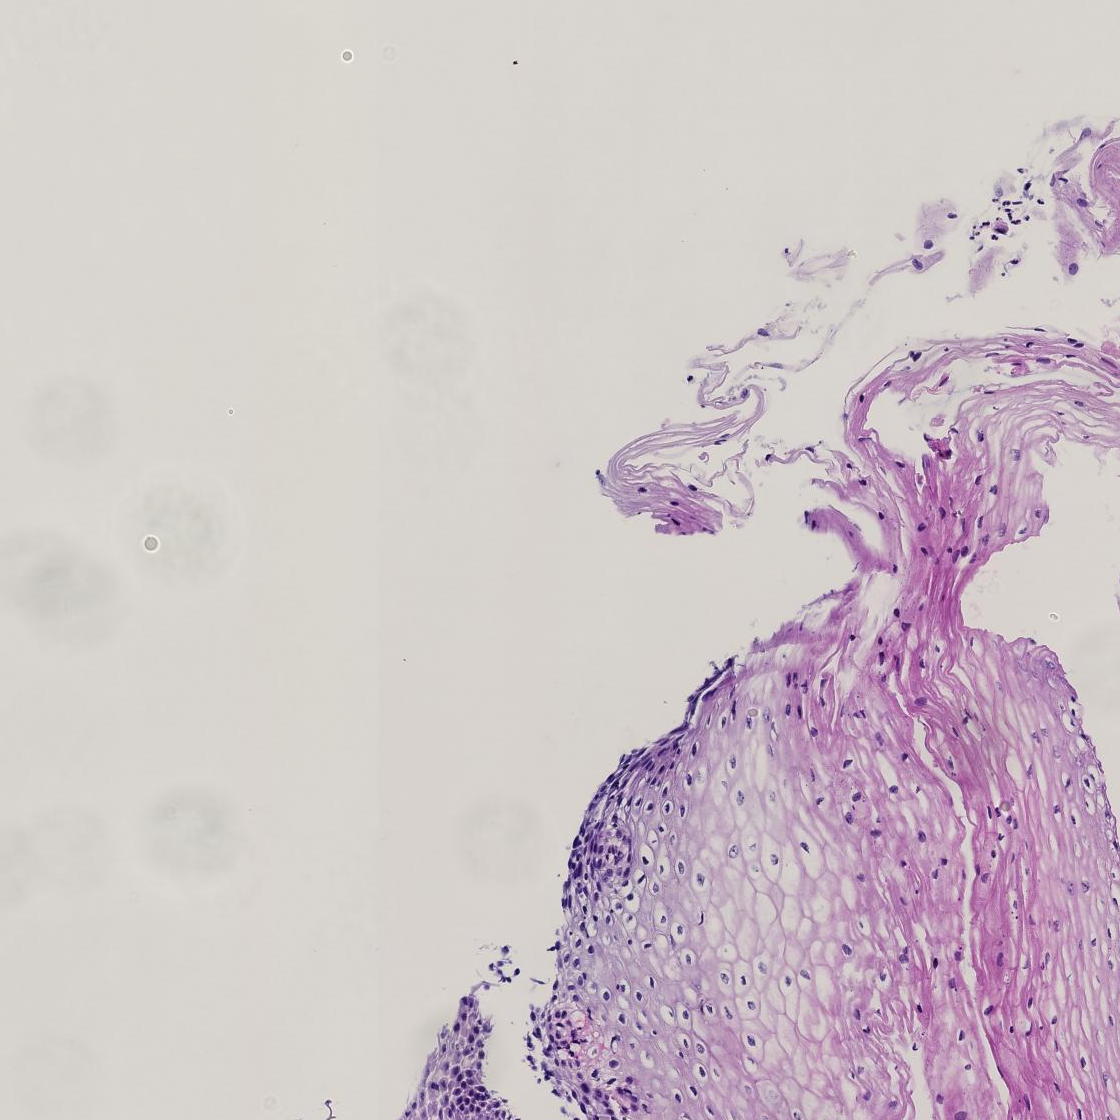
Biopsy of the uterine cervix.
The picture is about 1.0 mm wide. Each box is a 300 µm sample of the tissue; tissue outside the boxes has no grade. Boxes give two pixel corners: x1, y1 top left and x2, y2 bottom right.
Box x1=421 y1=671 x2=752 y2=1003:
Benign.